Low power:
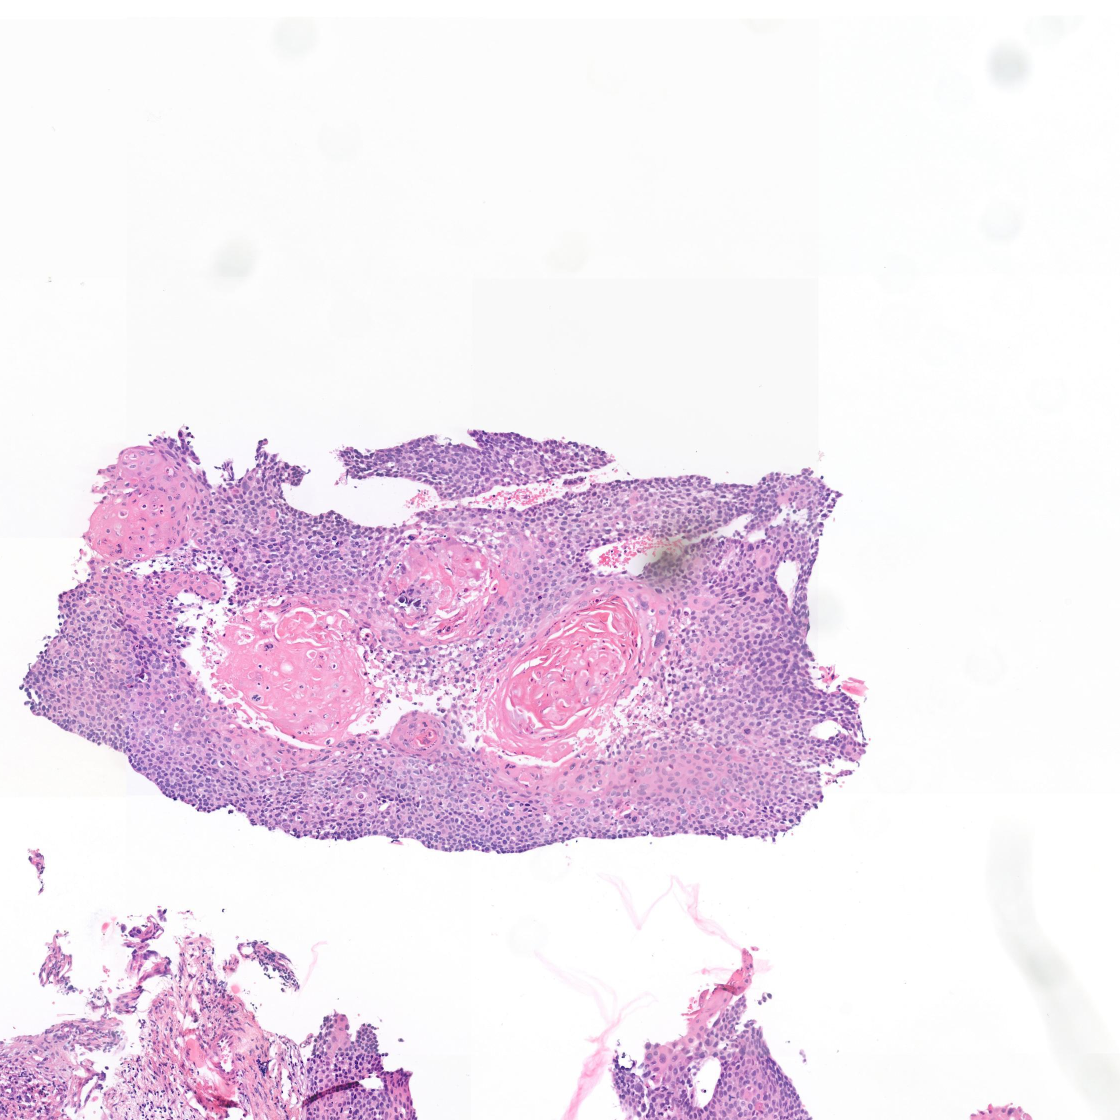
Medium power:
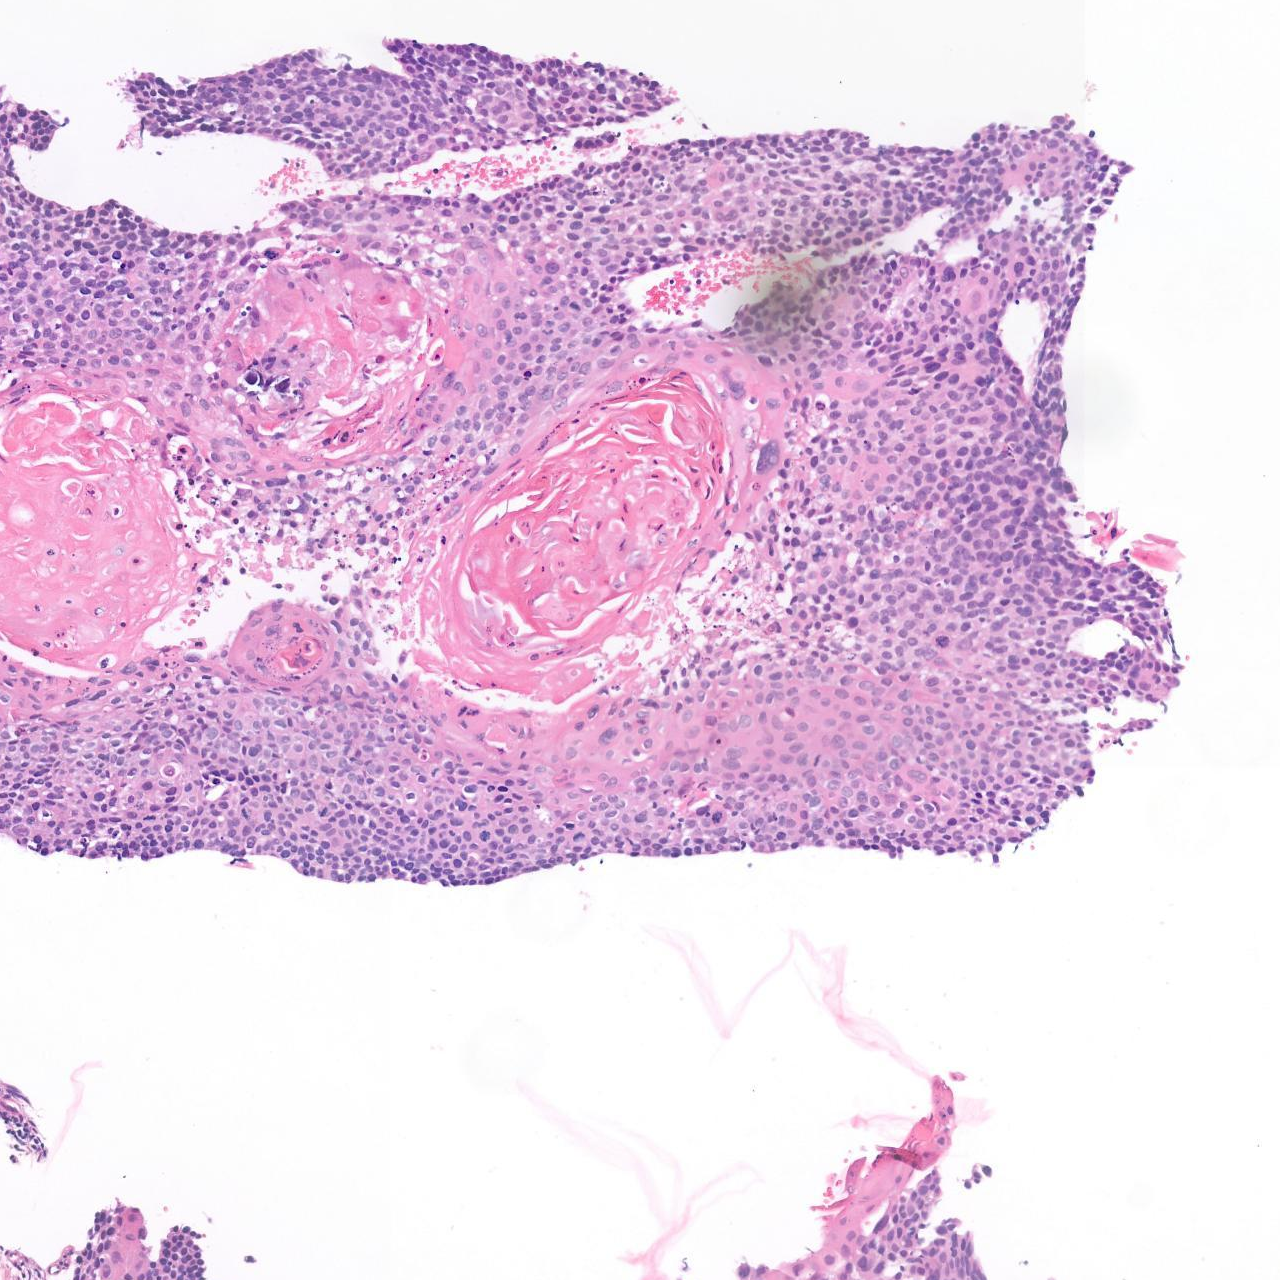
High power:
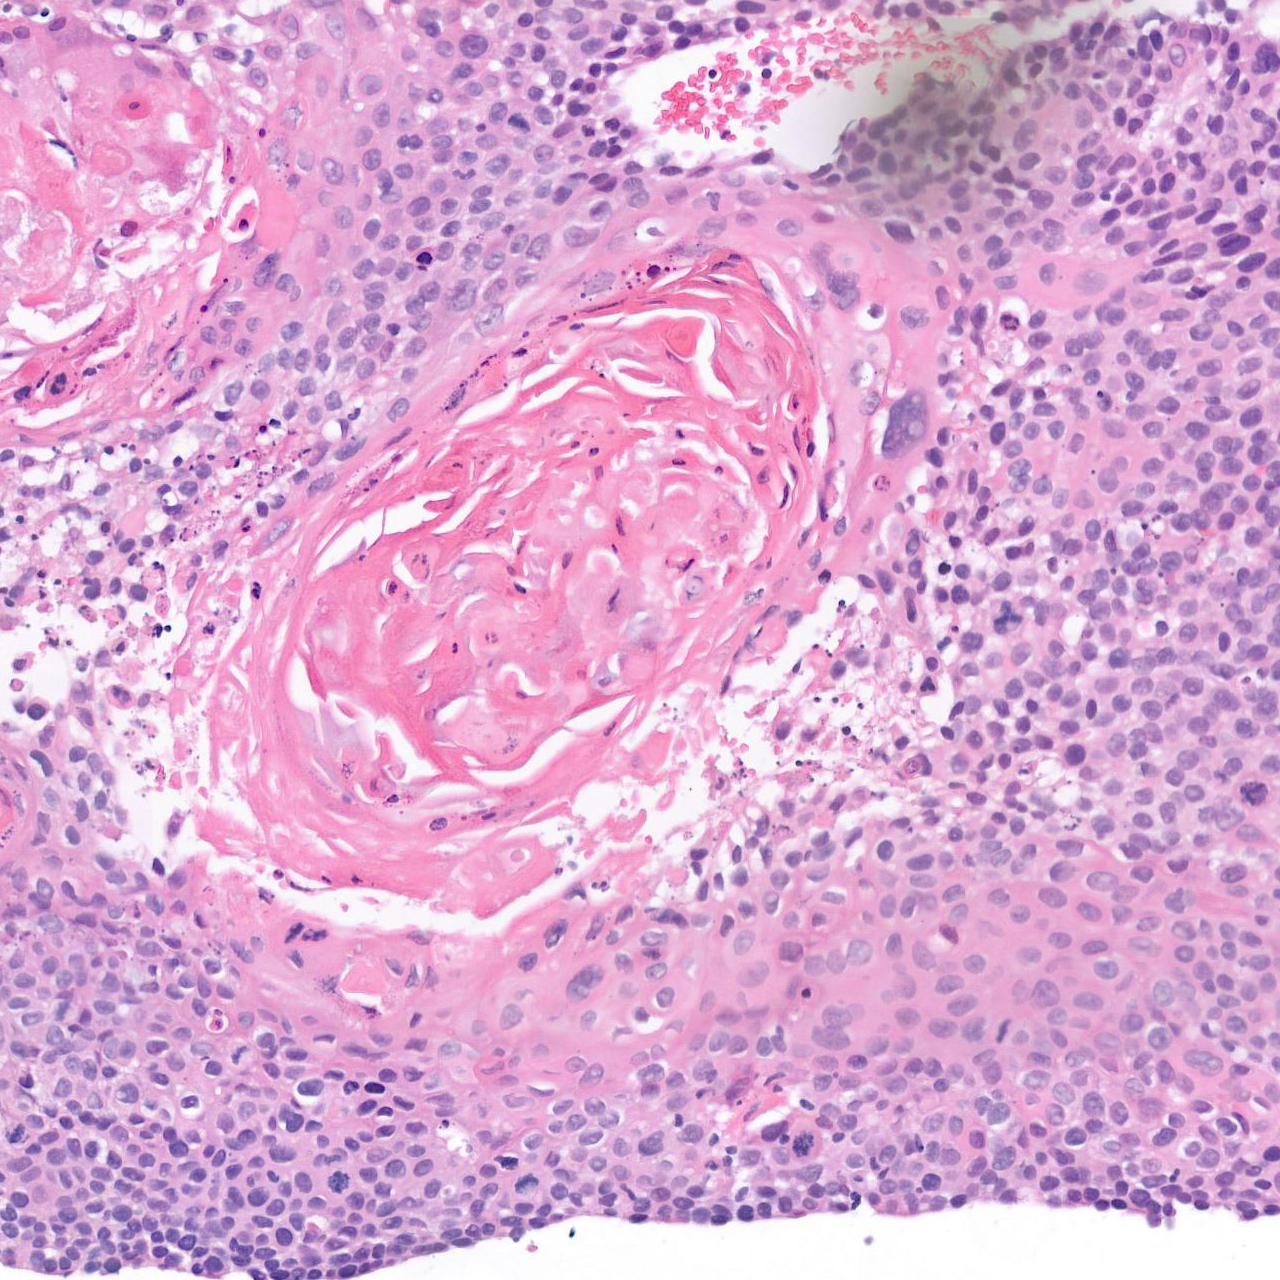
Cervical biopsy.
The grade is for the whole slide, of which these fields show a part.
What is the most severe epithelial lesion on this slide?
Slide grade: invasive squamous carcinoma.